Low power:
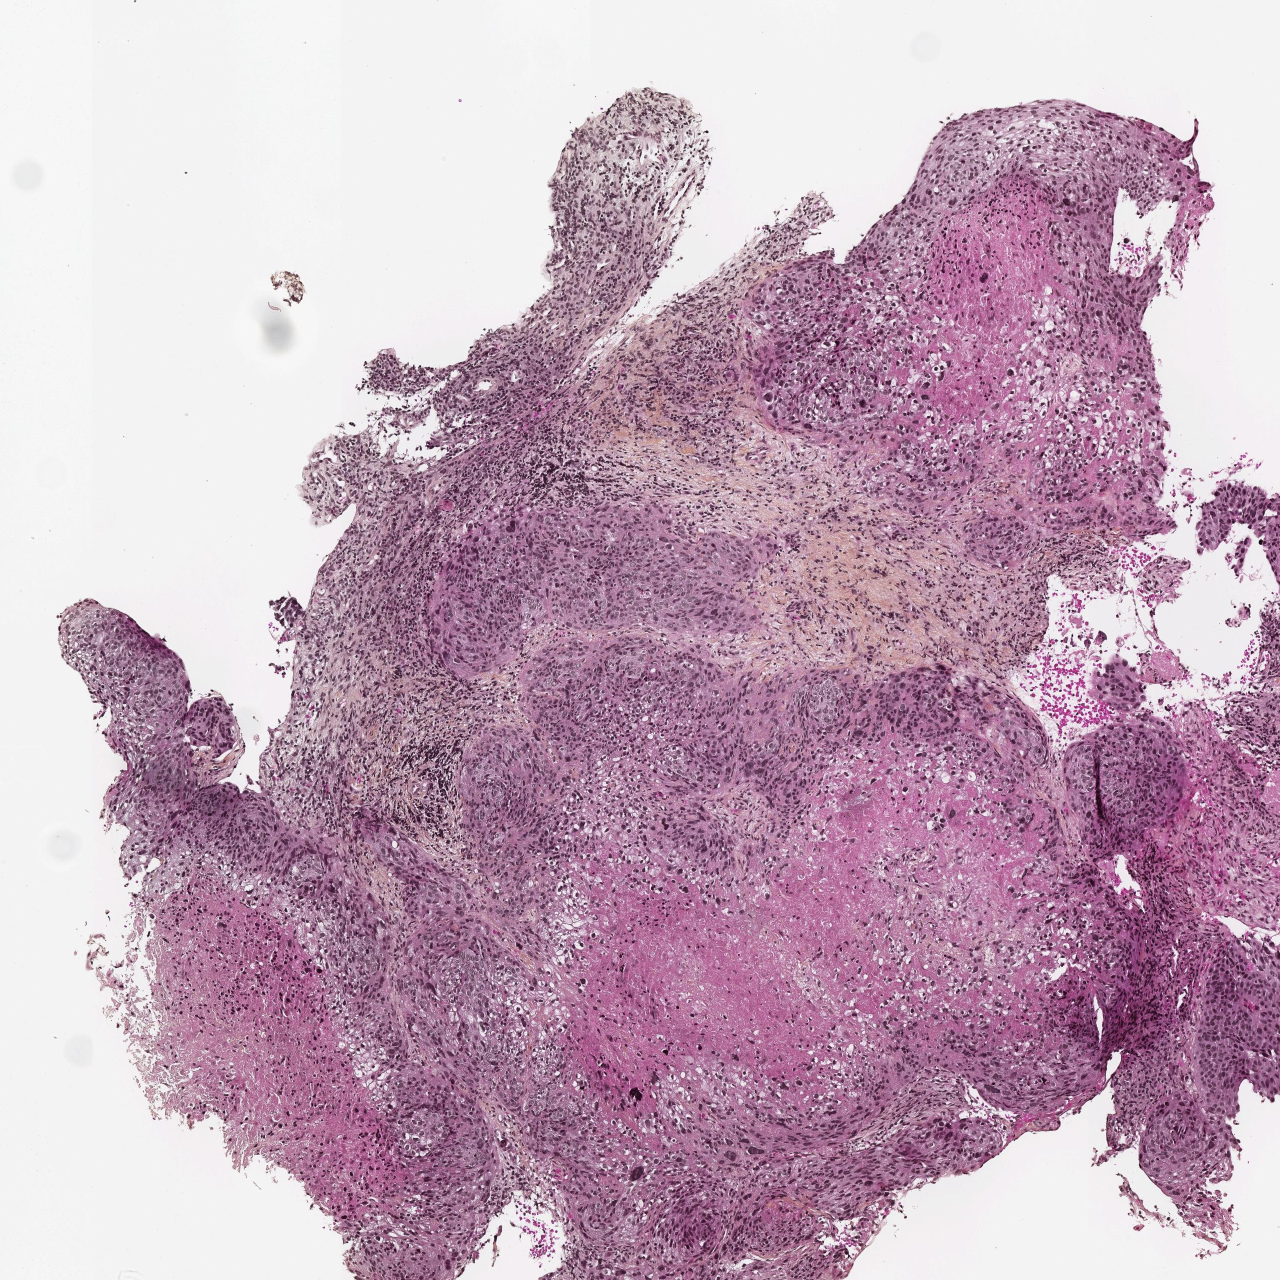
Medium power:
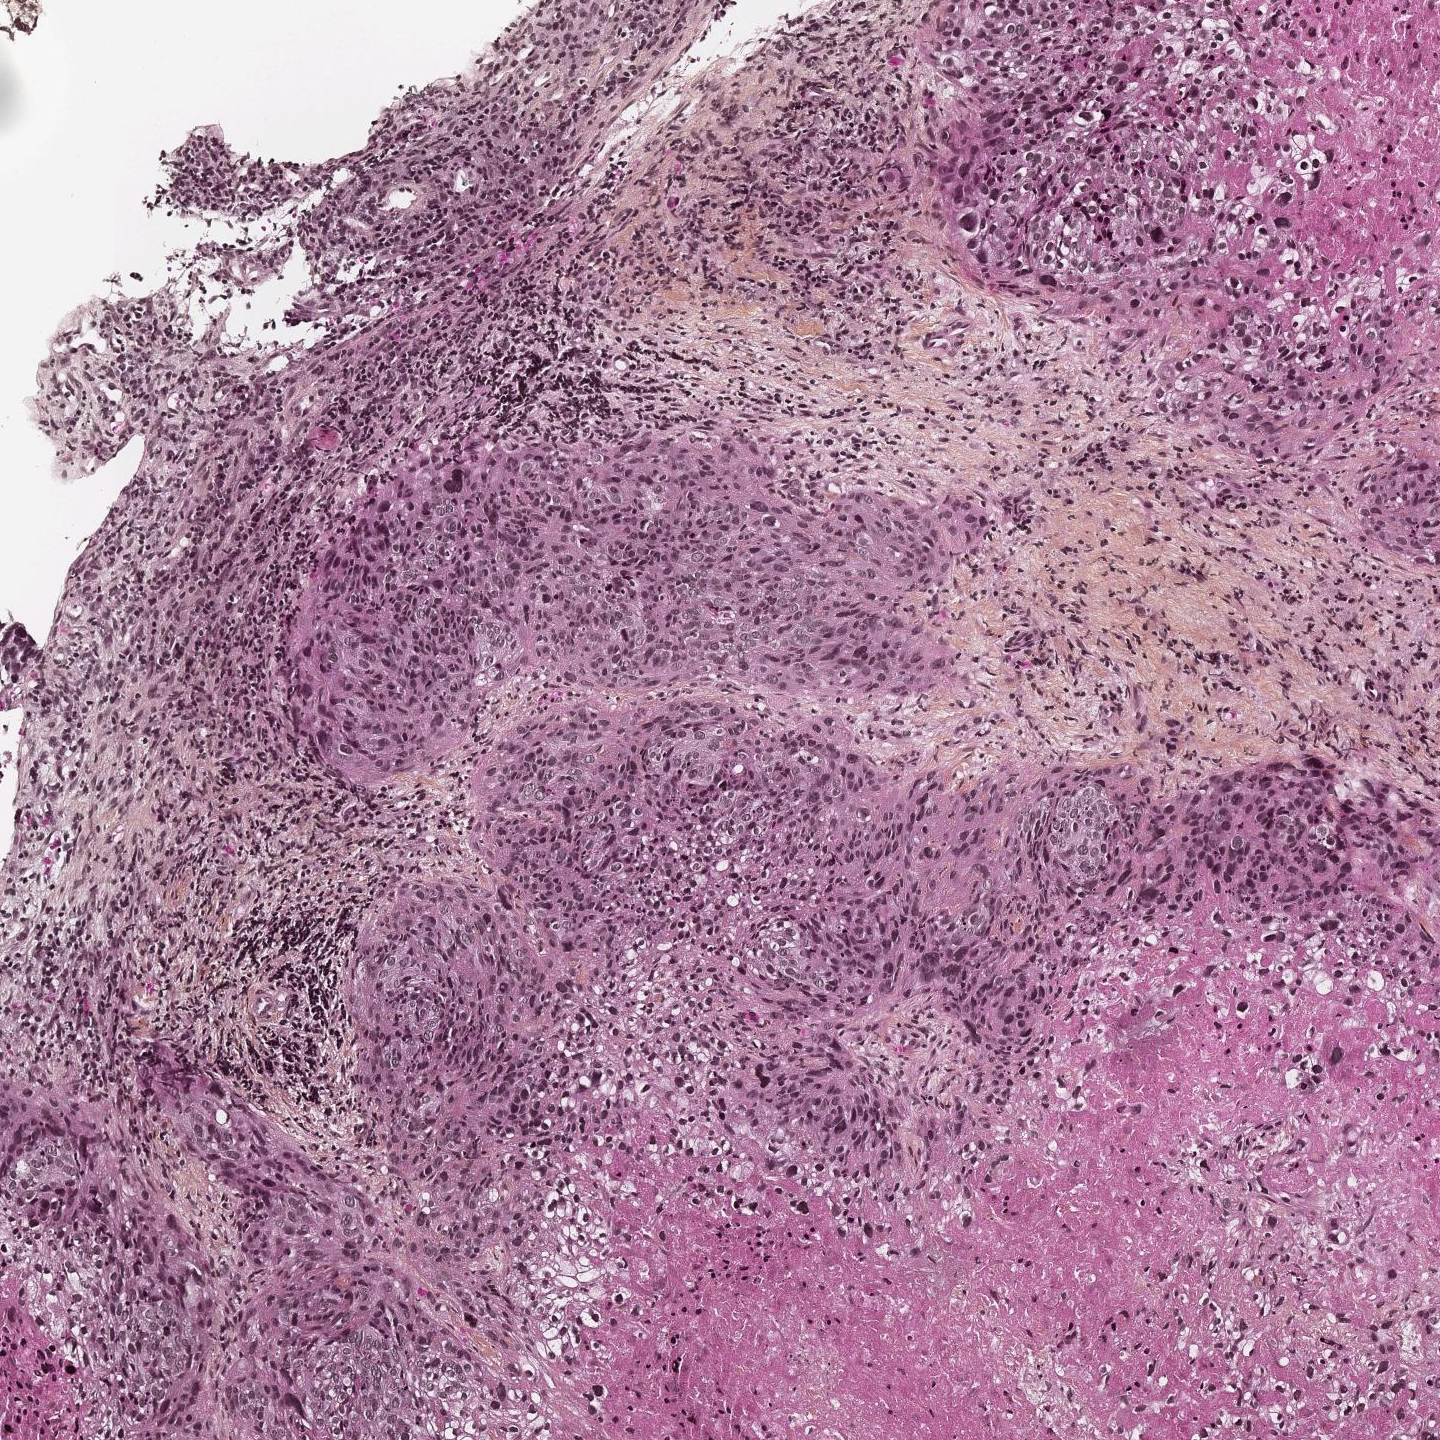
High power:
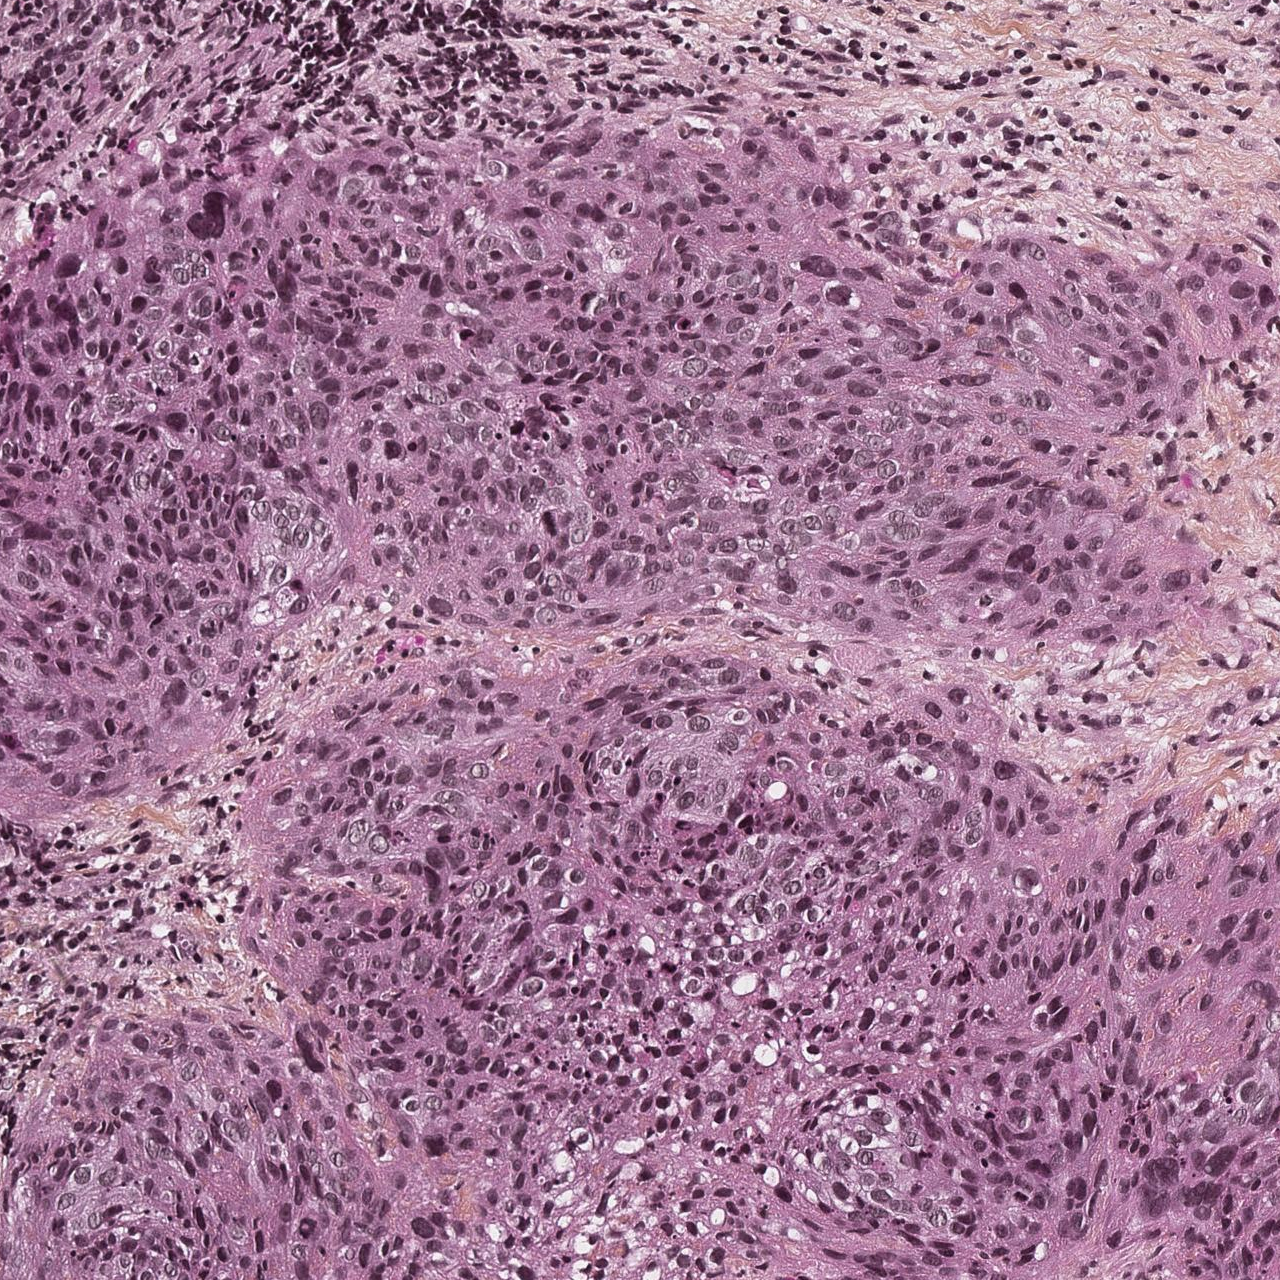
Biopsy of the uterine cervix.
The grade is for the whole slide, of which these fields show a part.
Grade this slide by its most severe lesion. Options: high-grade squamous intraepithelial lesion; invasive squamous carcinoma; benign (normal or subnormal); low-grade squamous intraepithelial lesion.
Invasive squamous carcinoma.